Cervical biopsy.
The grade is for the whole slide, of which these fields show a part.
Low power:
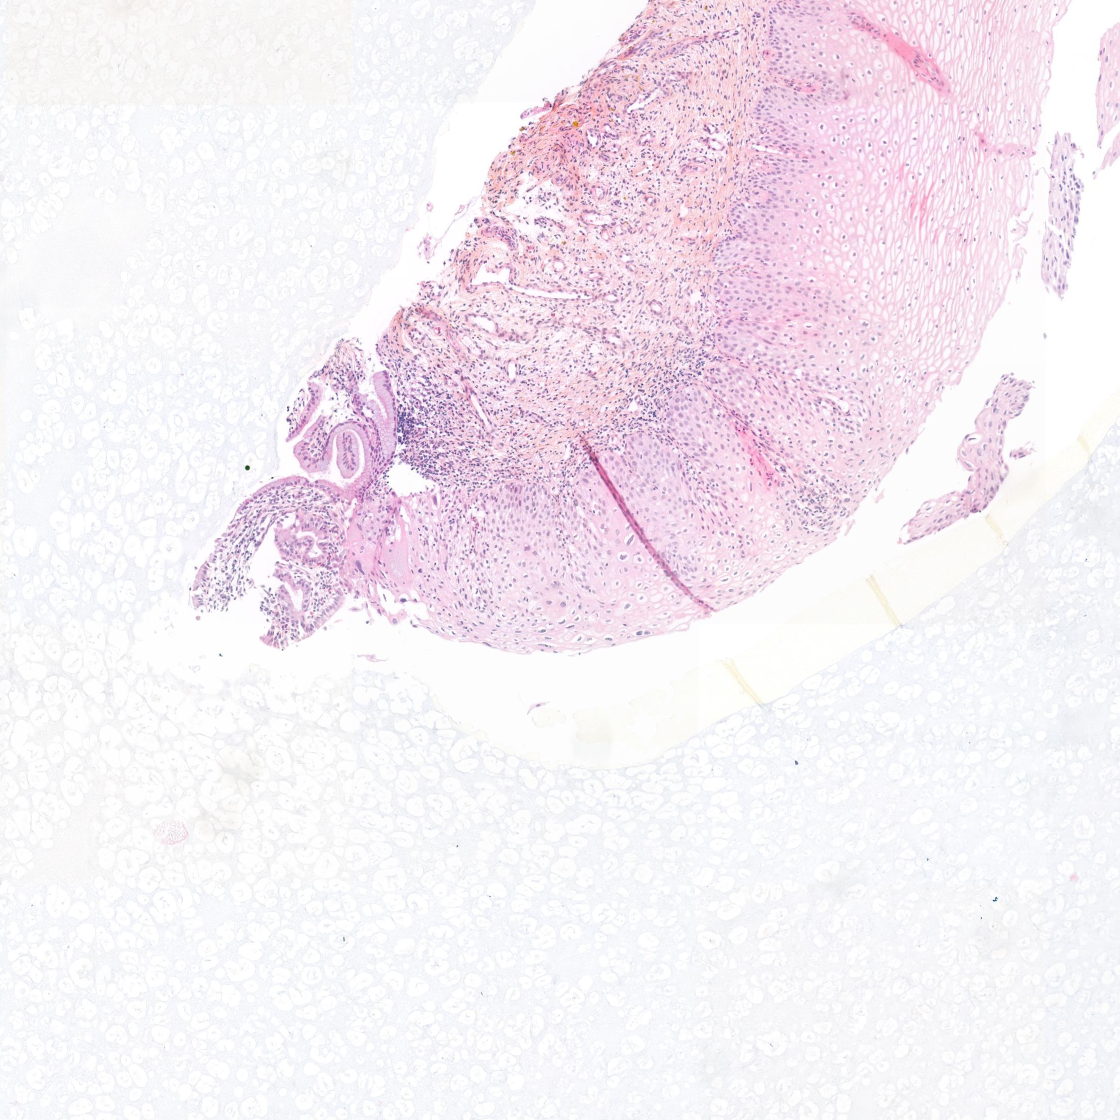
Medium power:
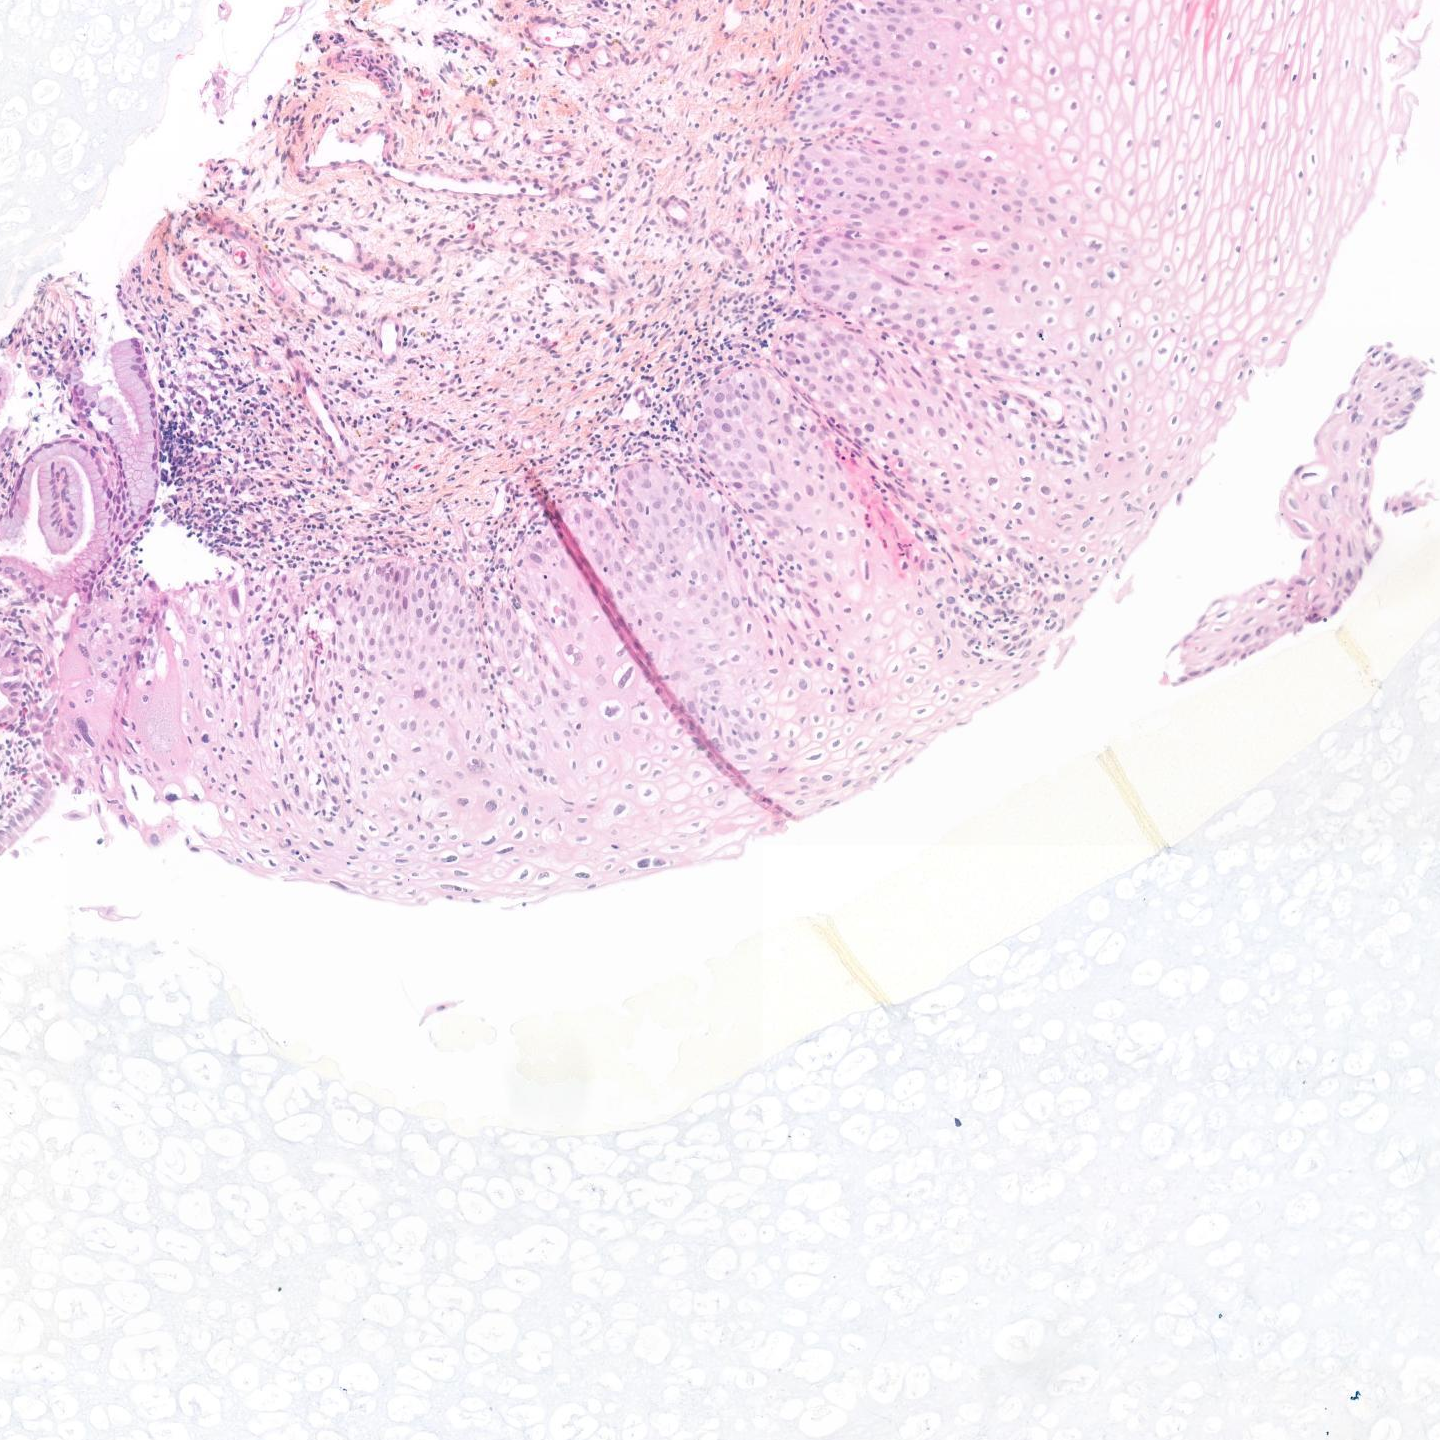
Most severe finding on the slide: LSIL (low-grade squamous intraepithelial lesion).